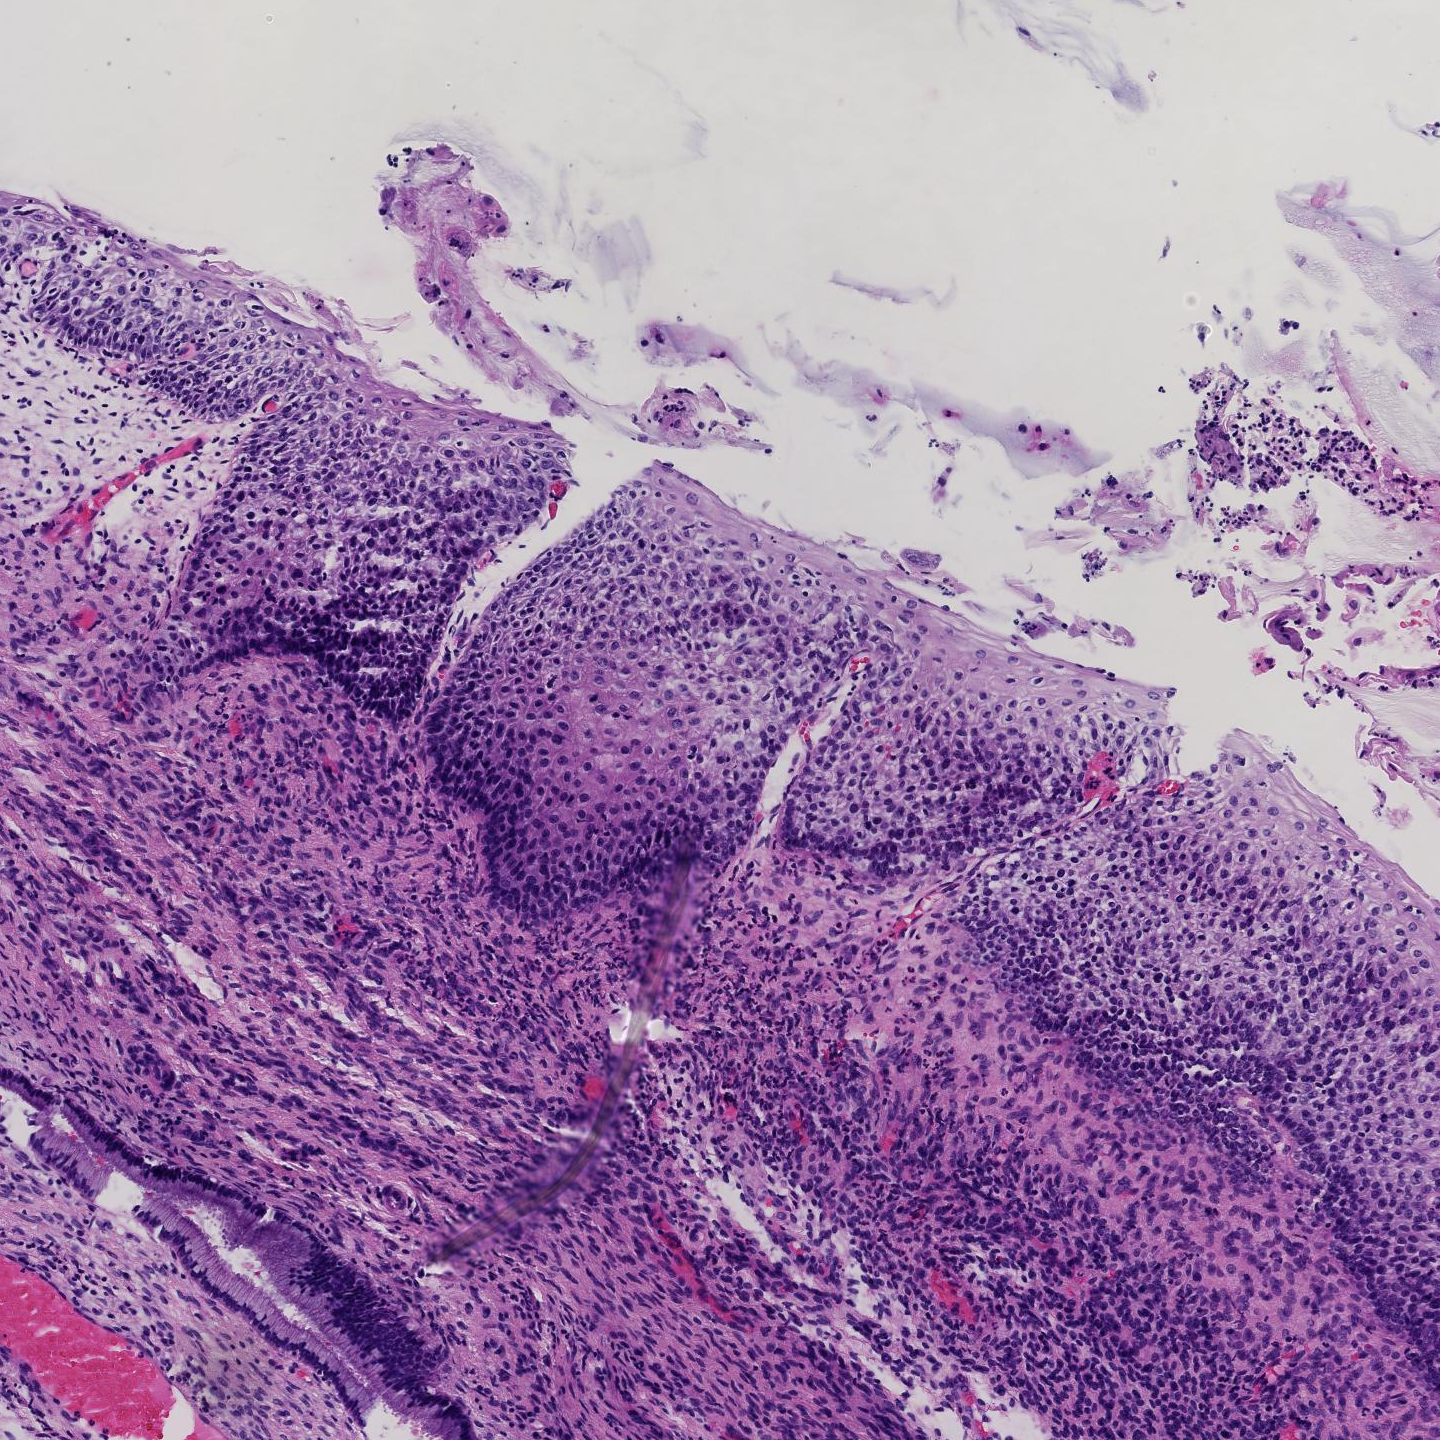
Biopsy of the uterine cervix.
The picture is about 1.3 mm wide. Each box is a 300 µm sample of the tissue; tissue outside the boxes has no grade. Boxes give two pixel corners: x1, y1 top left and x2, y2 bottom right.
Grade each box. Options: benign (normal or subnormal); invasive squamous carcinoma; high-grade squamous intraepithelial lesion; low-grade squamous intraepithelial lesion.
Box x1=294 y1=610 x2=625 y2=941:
Benign (normal or subnormal).
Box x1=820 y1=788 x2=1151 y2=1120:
Benign (normal or subnormal).
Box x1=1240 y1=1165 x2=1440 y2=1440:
Benign (normal or subnormal).